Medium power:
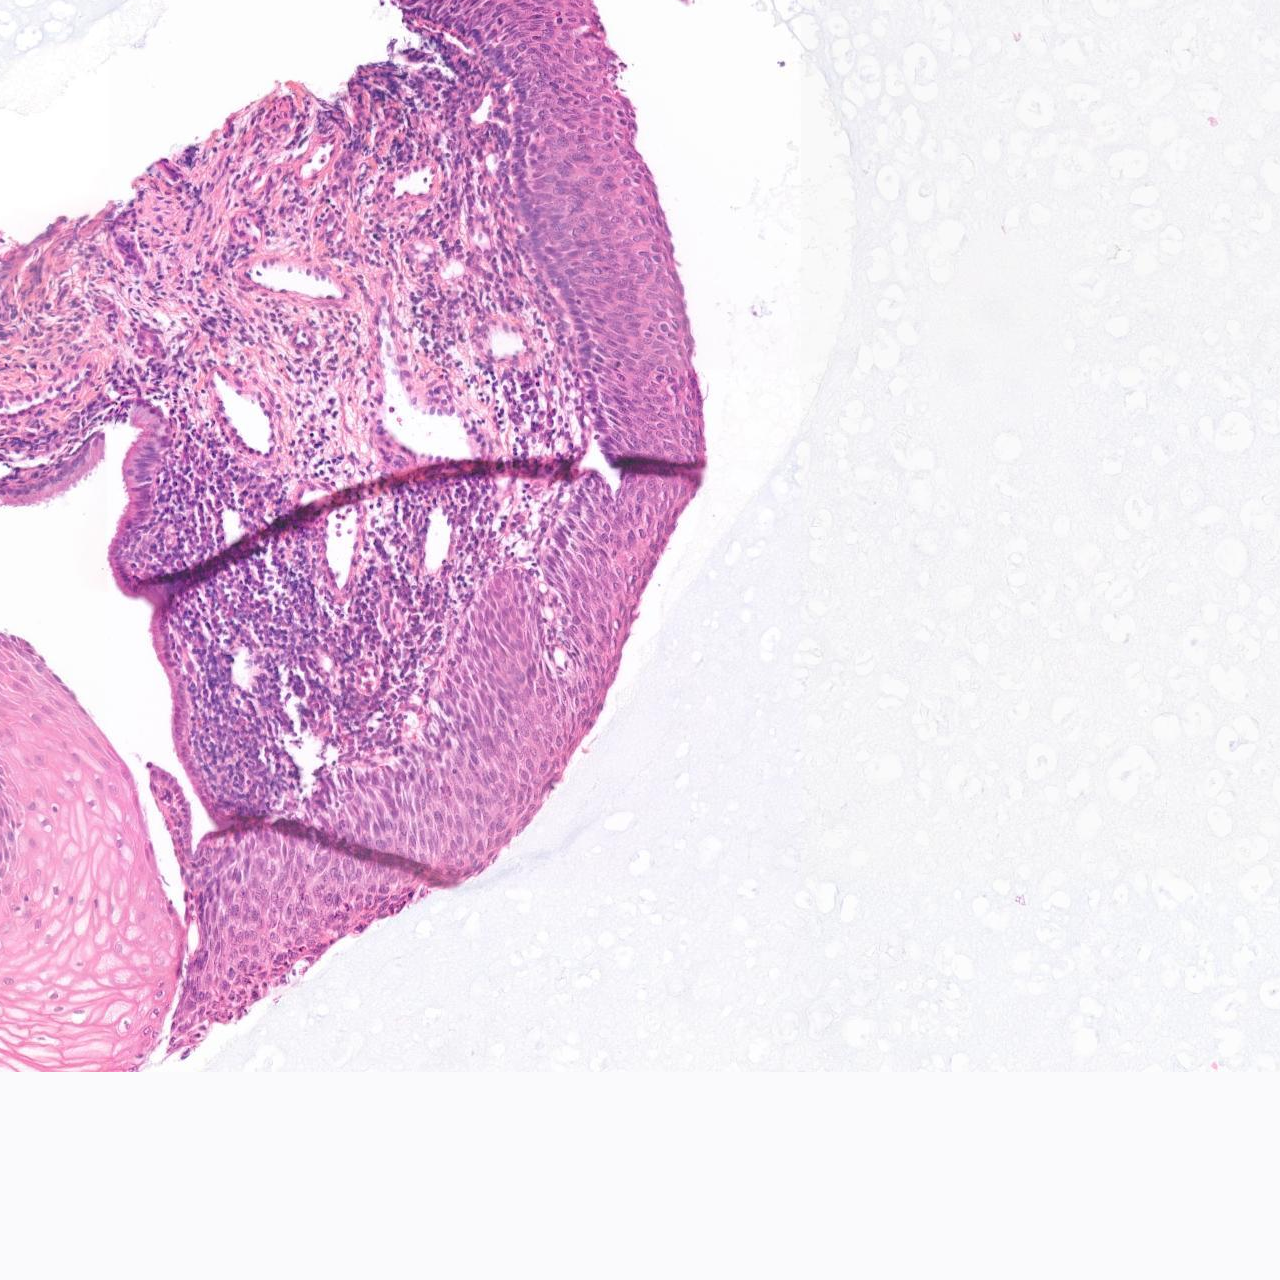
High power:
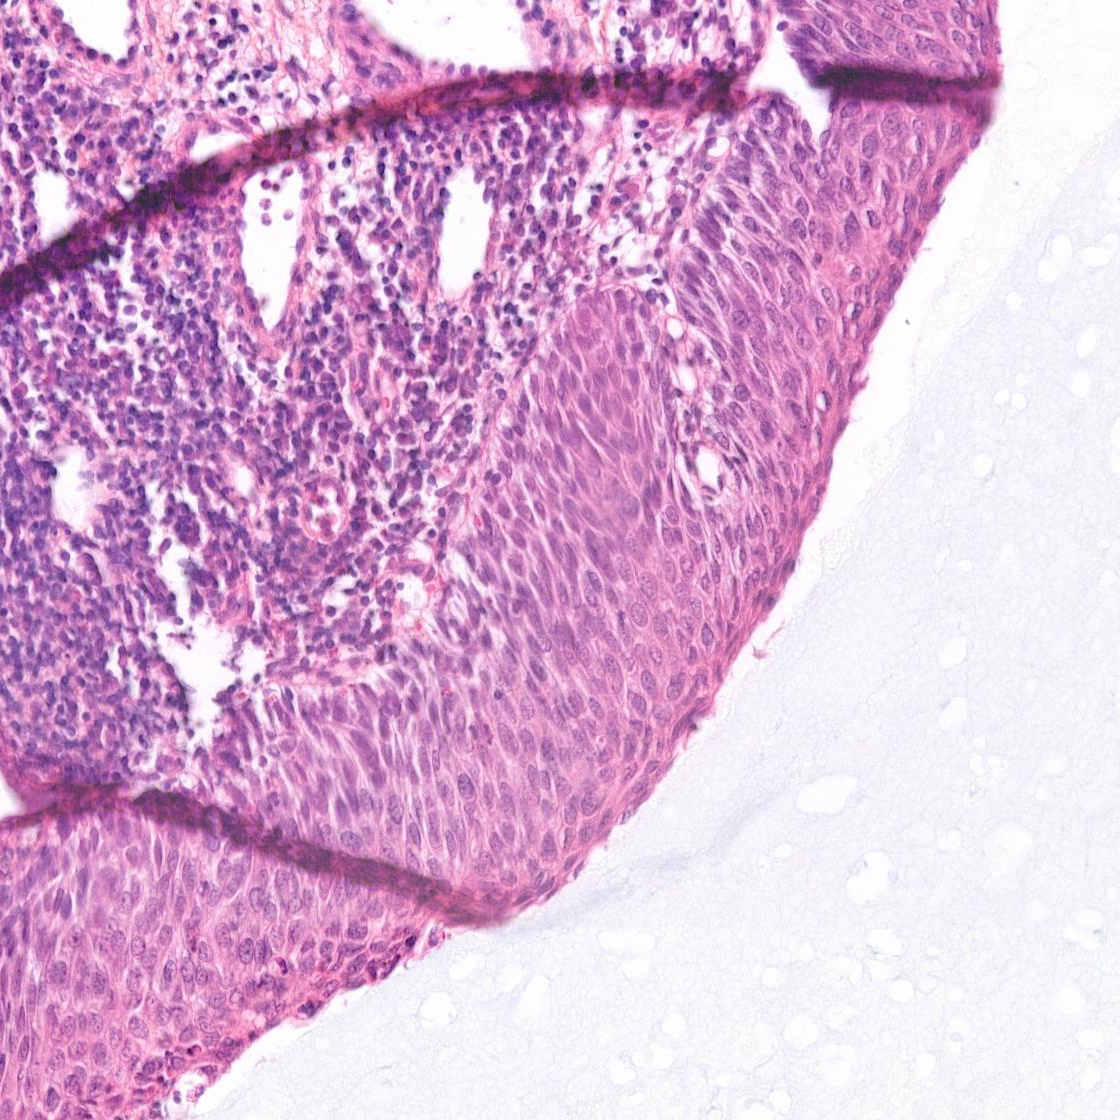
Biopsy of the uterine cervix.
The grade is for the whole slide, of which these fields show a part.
HSIL (high-grade squamous intraepithelial lesion).